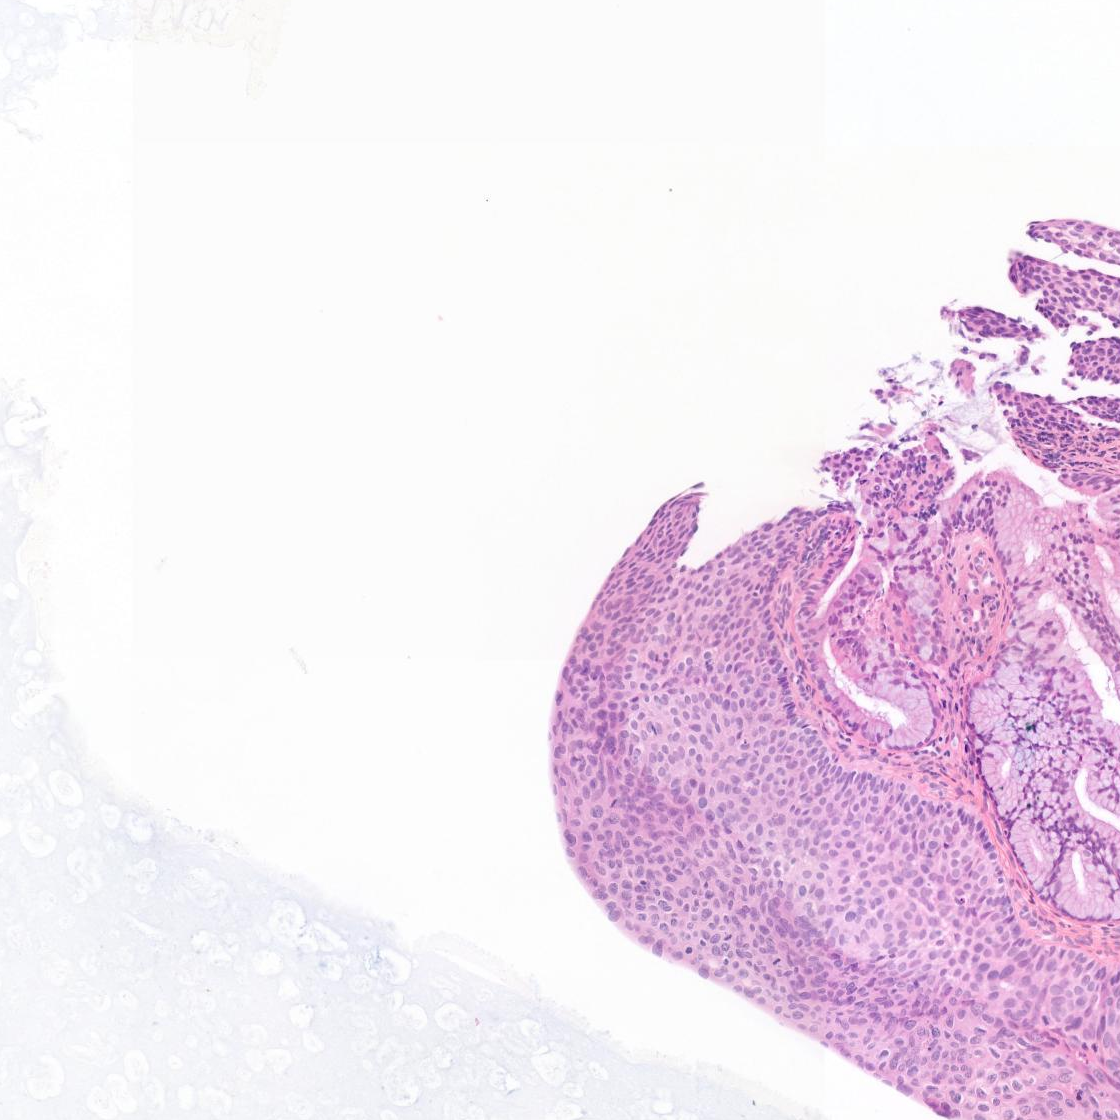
Biopsy of the uterine cervix.
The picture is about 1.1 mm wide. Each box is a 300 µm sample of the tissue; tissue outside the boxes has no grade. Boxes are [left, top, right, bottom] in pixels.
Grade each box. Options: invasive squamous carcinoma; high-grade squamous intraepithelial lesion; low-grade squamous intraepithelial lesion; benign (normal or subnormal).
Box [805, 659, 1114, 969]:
High-grade squamous intraepithelial lesion.
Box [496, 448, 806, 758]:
High-grade squamous intraepithelial lesion.